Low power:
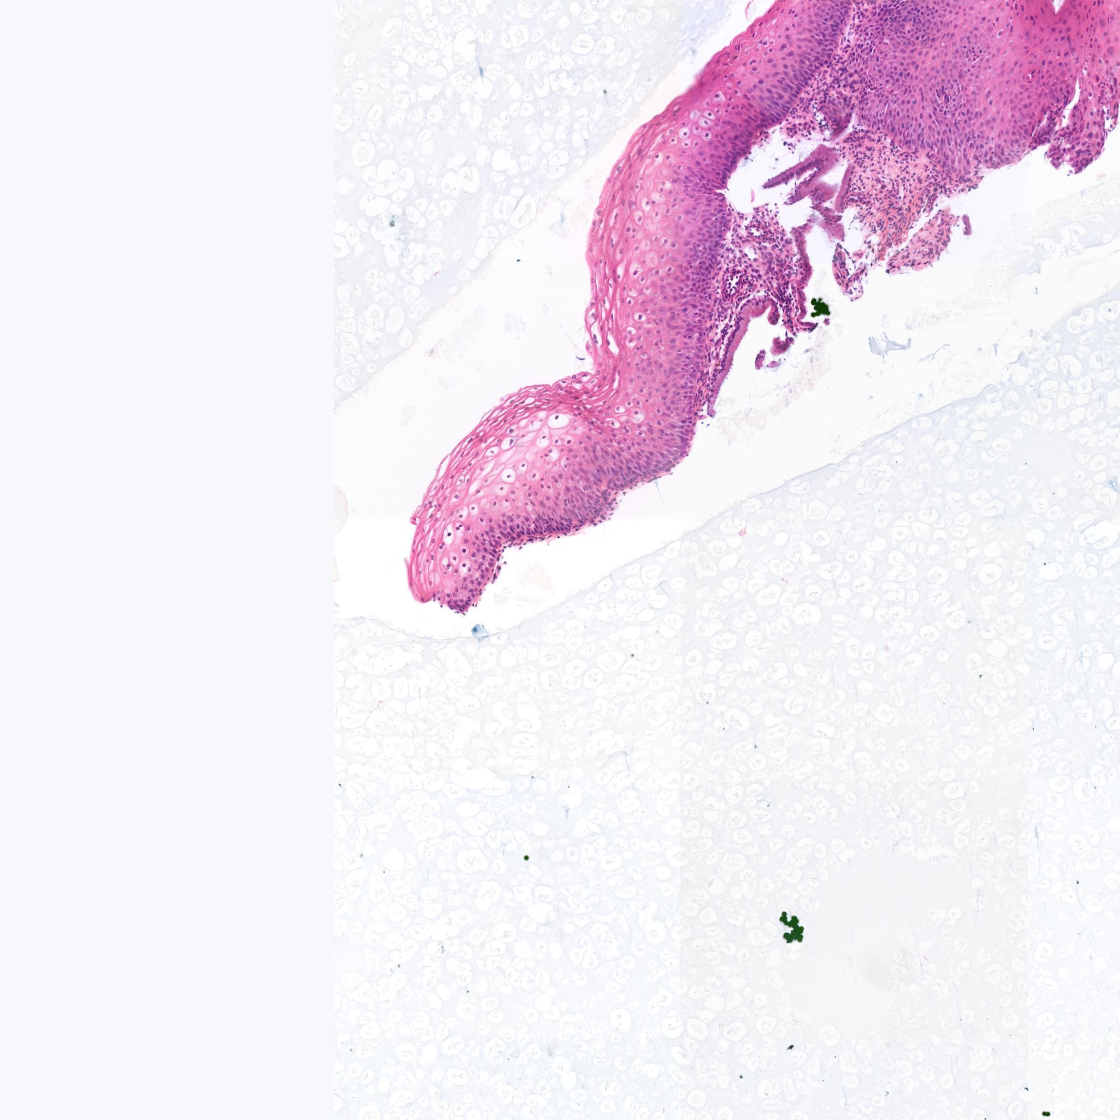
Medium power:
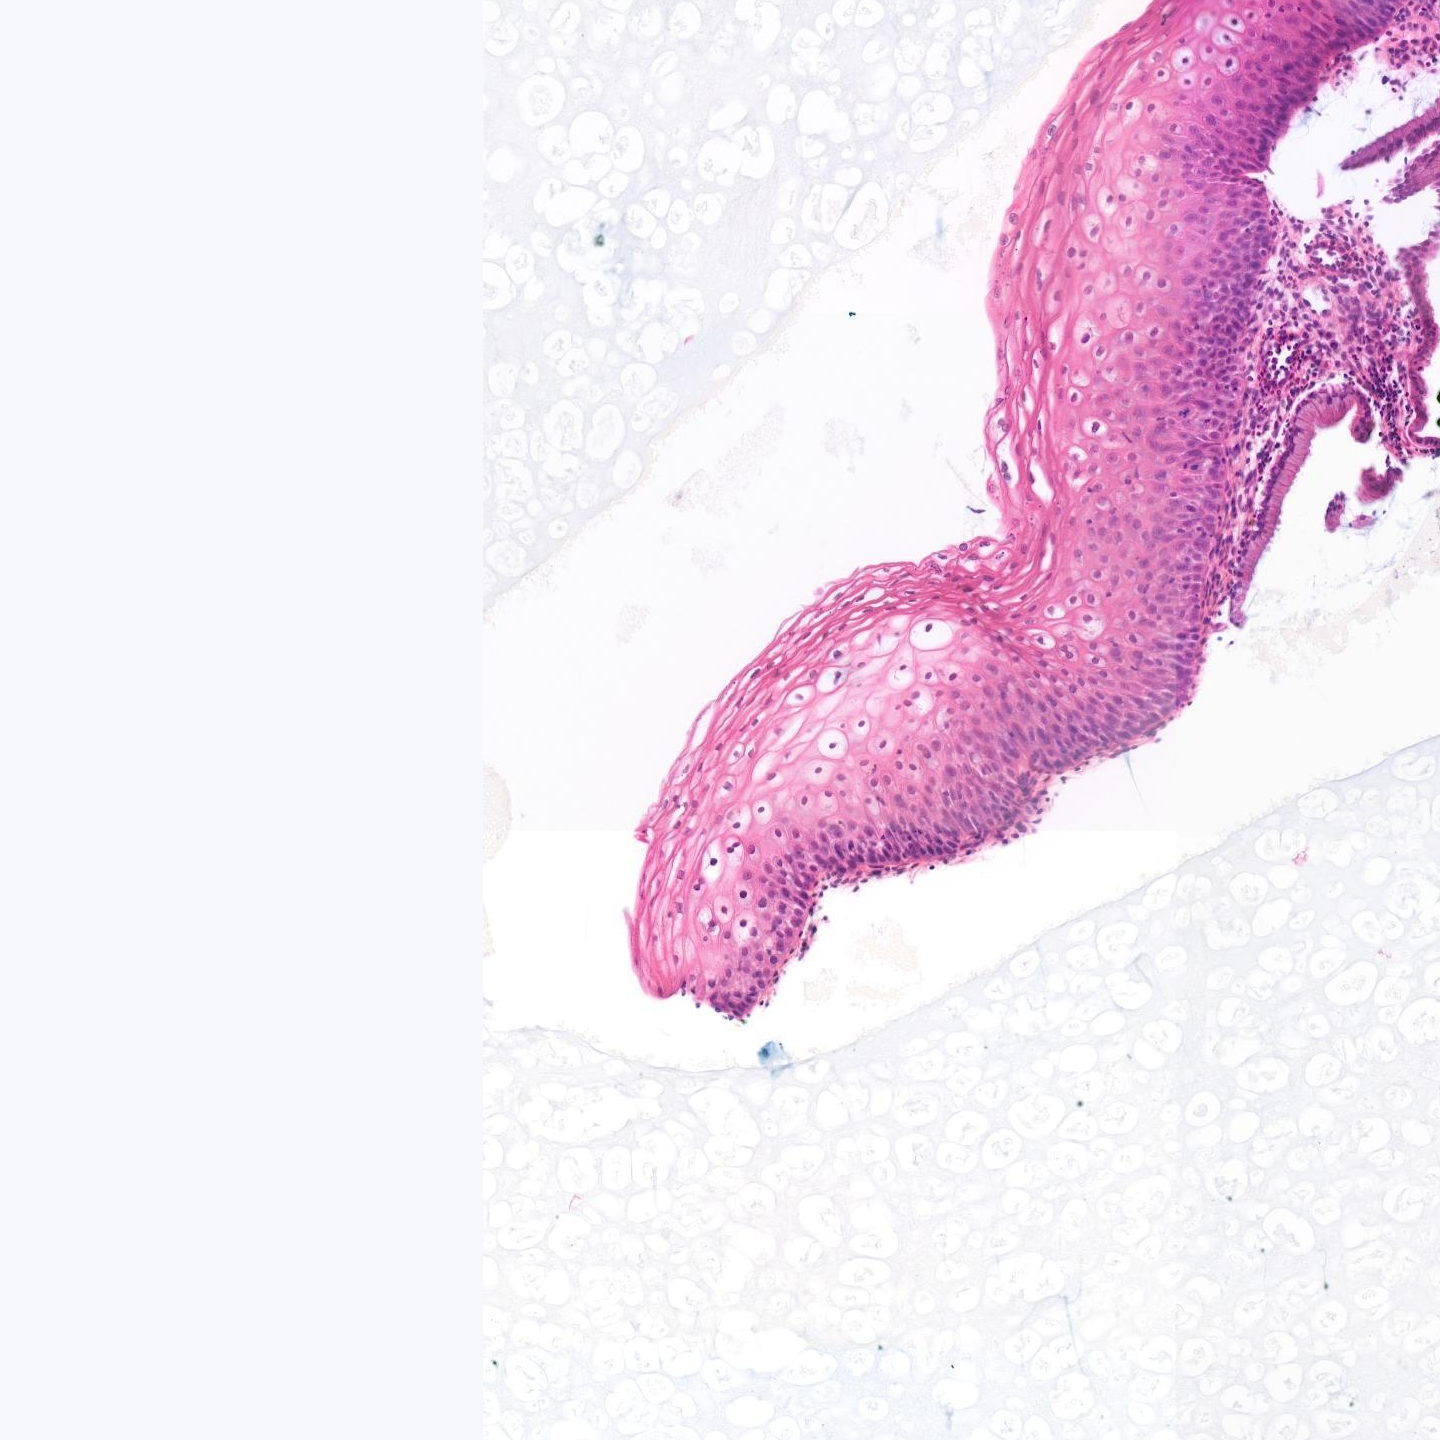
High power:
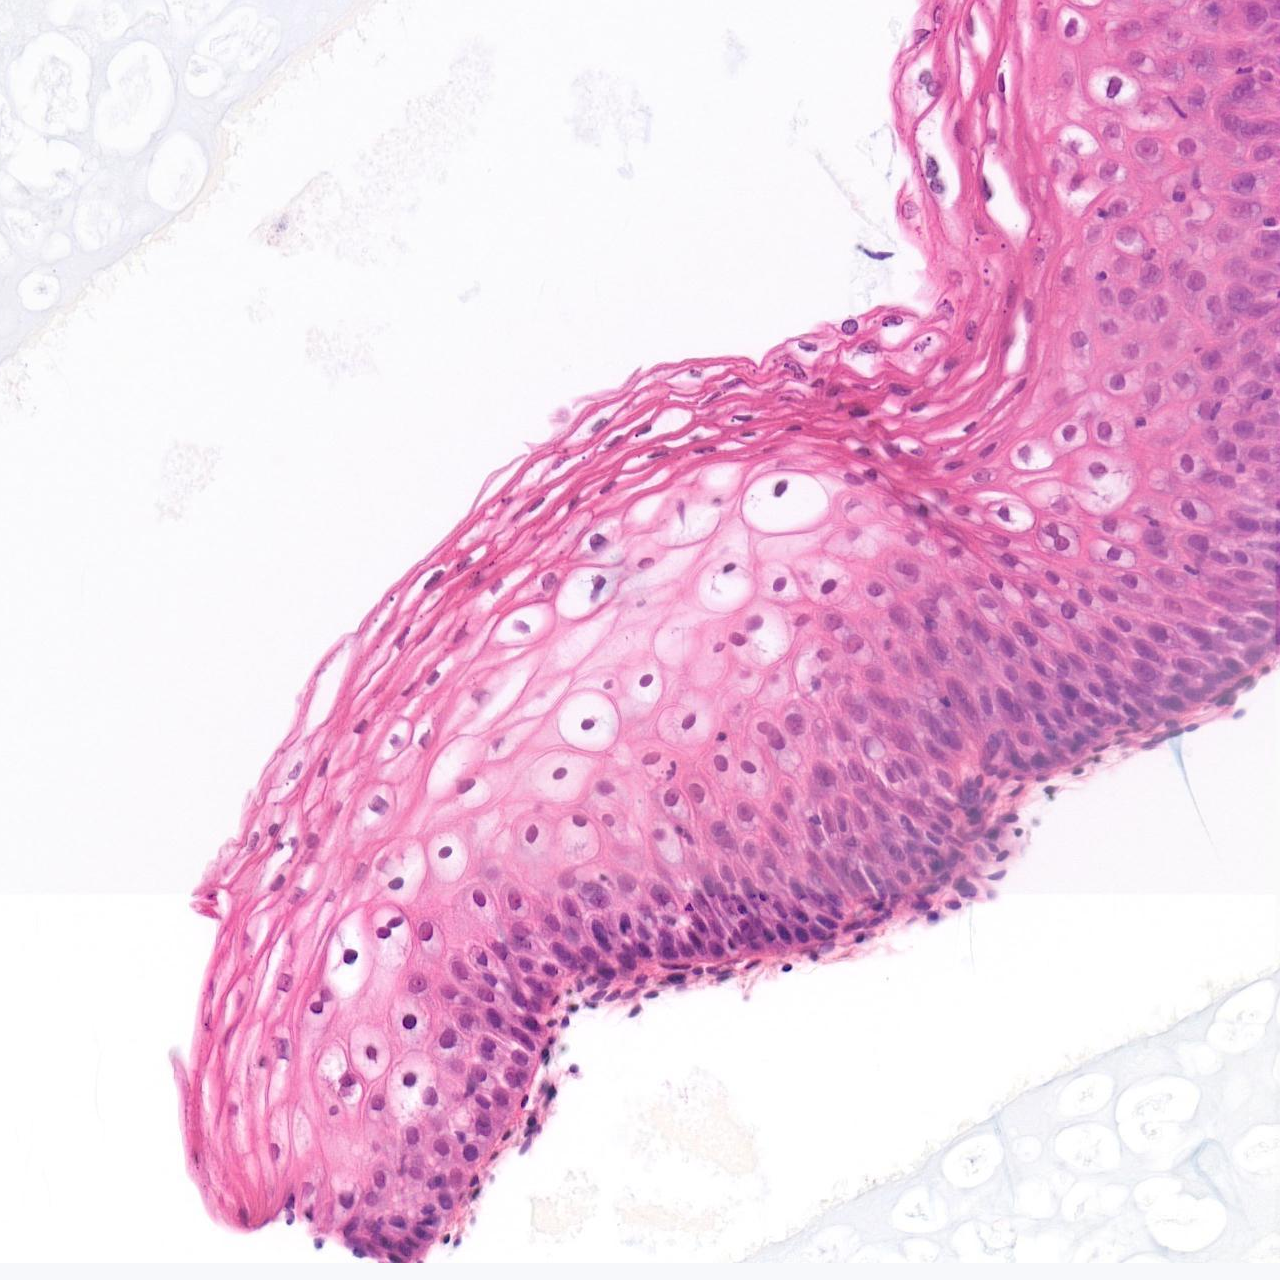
Biopsy of the uterine cervix.
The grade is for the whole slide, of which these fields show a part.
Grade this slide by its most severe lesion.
Slide grade: low-grade squamous intraepithelial lesion.